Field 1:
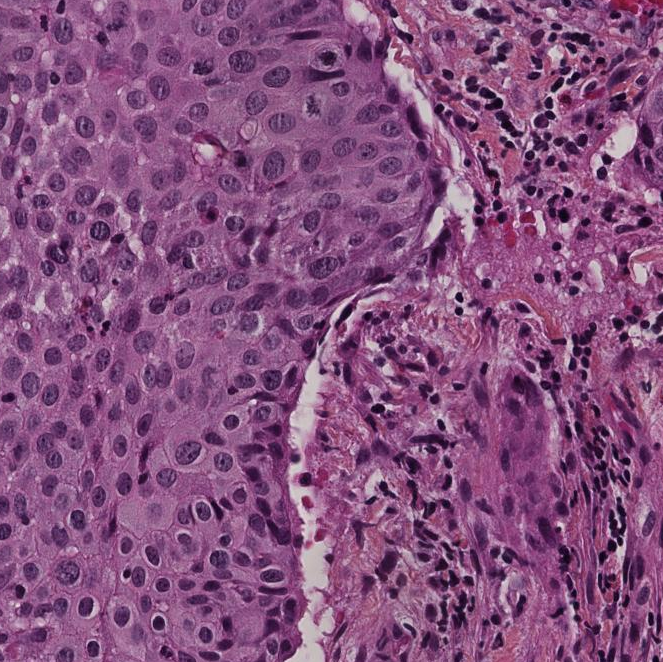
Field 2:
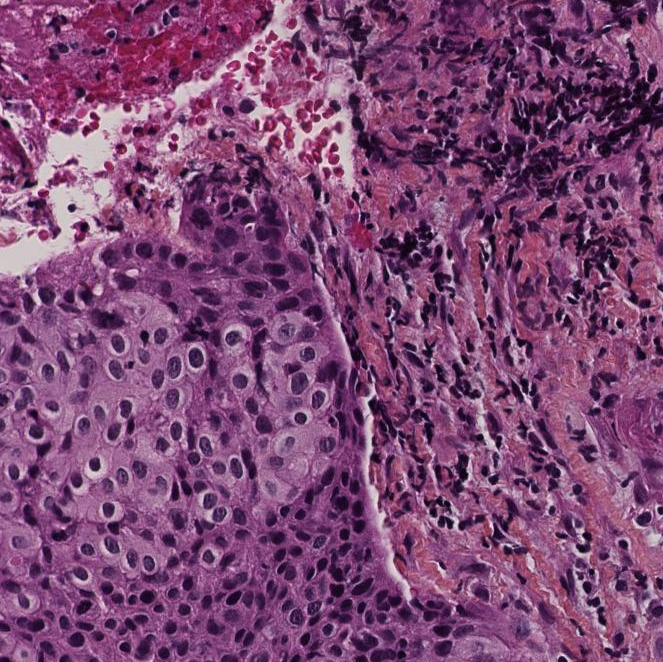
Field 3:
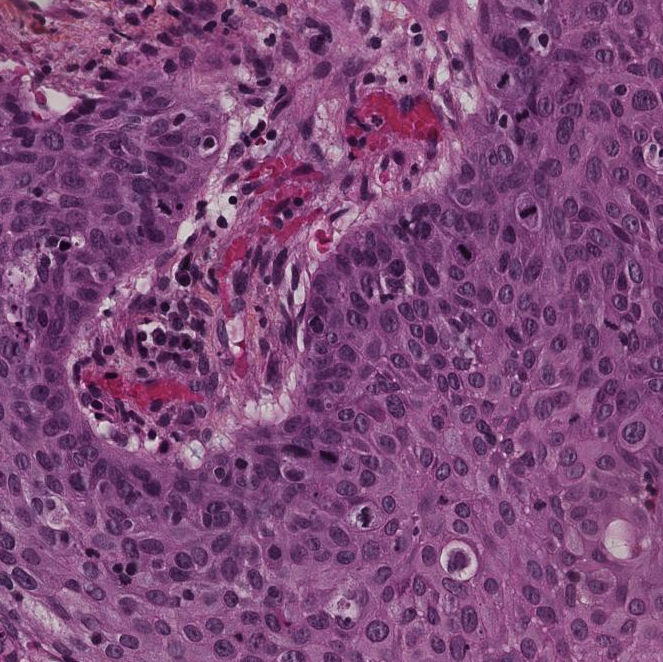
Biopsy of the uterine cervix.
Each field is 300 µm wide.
Field 1: invasive squamous carcinoma.
Field 2: invasive squamous carcinoma.
Field 3: invasive squamous carcinoma.